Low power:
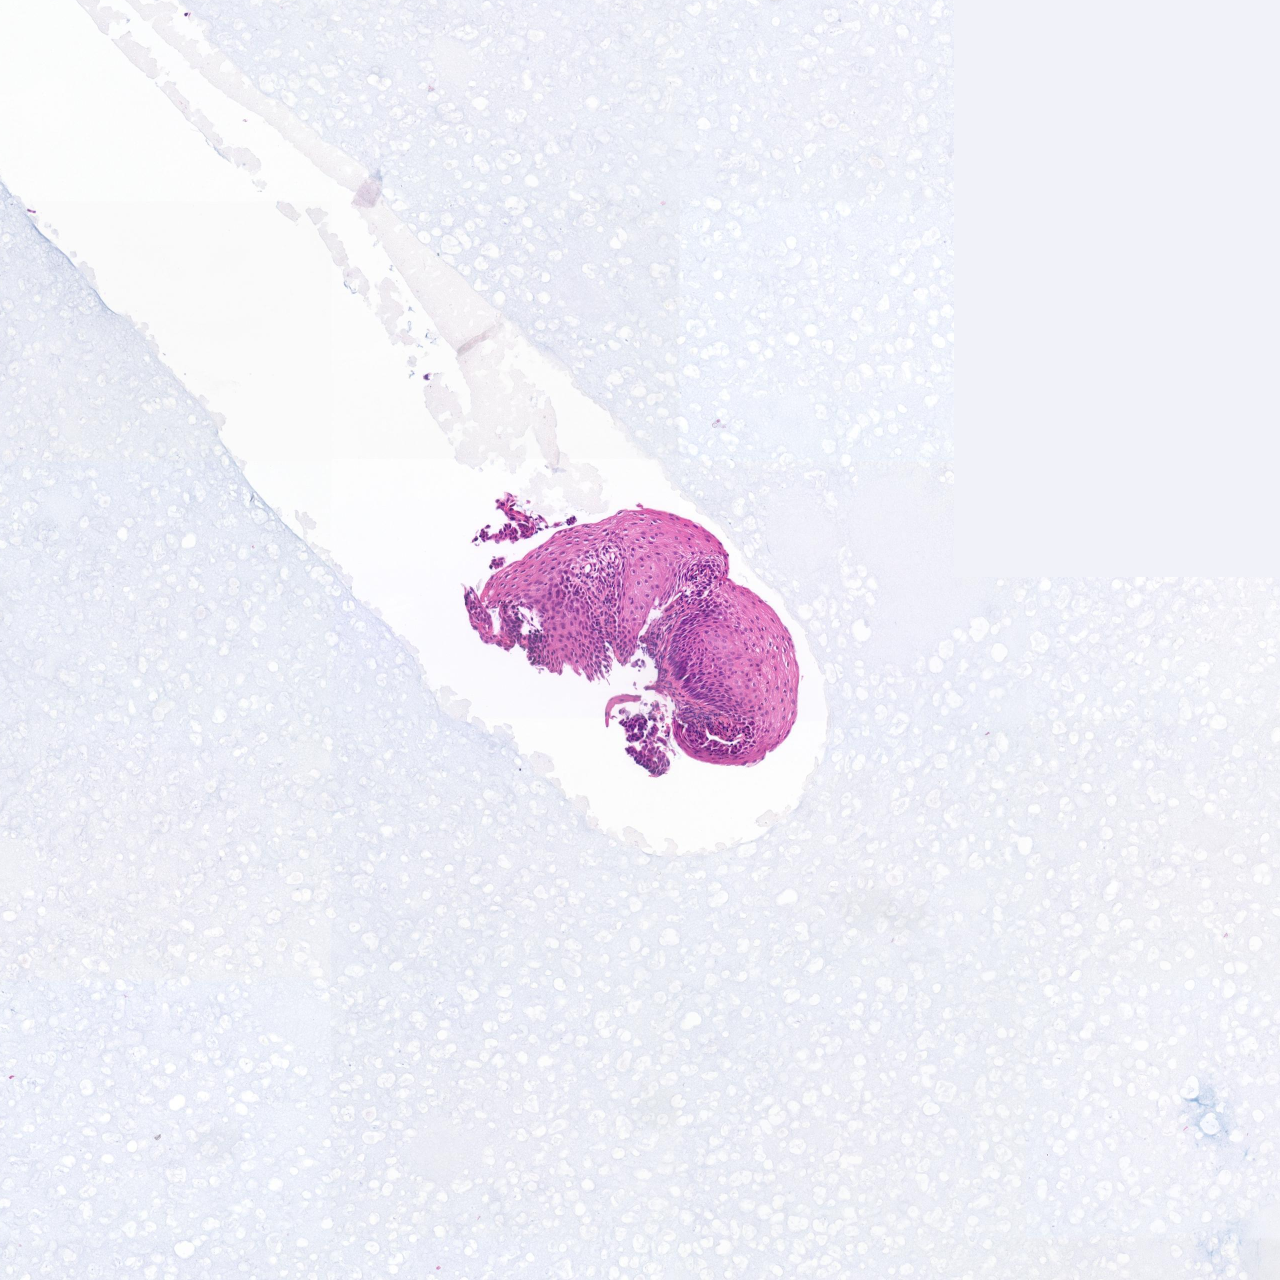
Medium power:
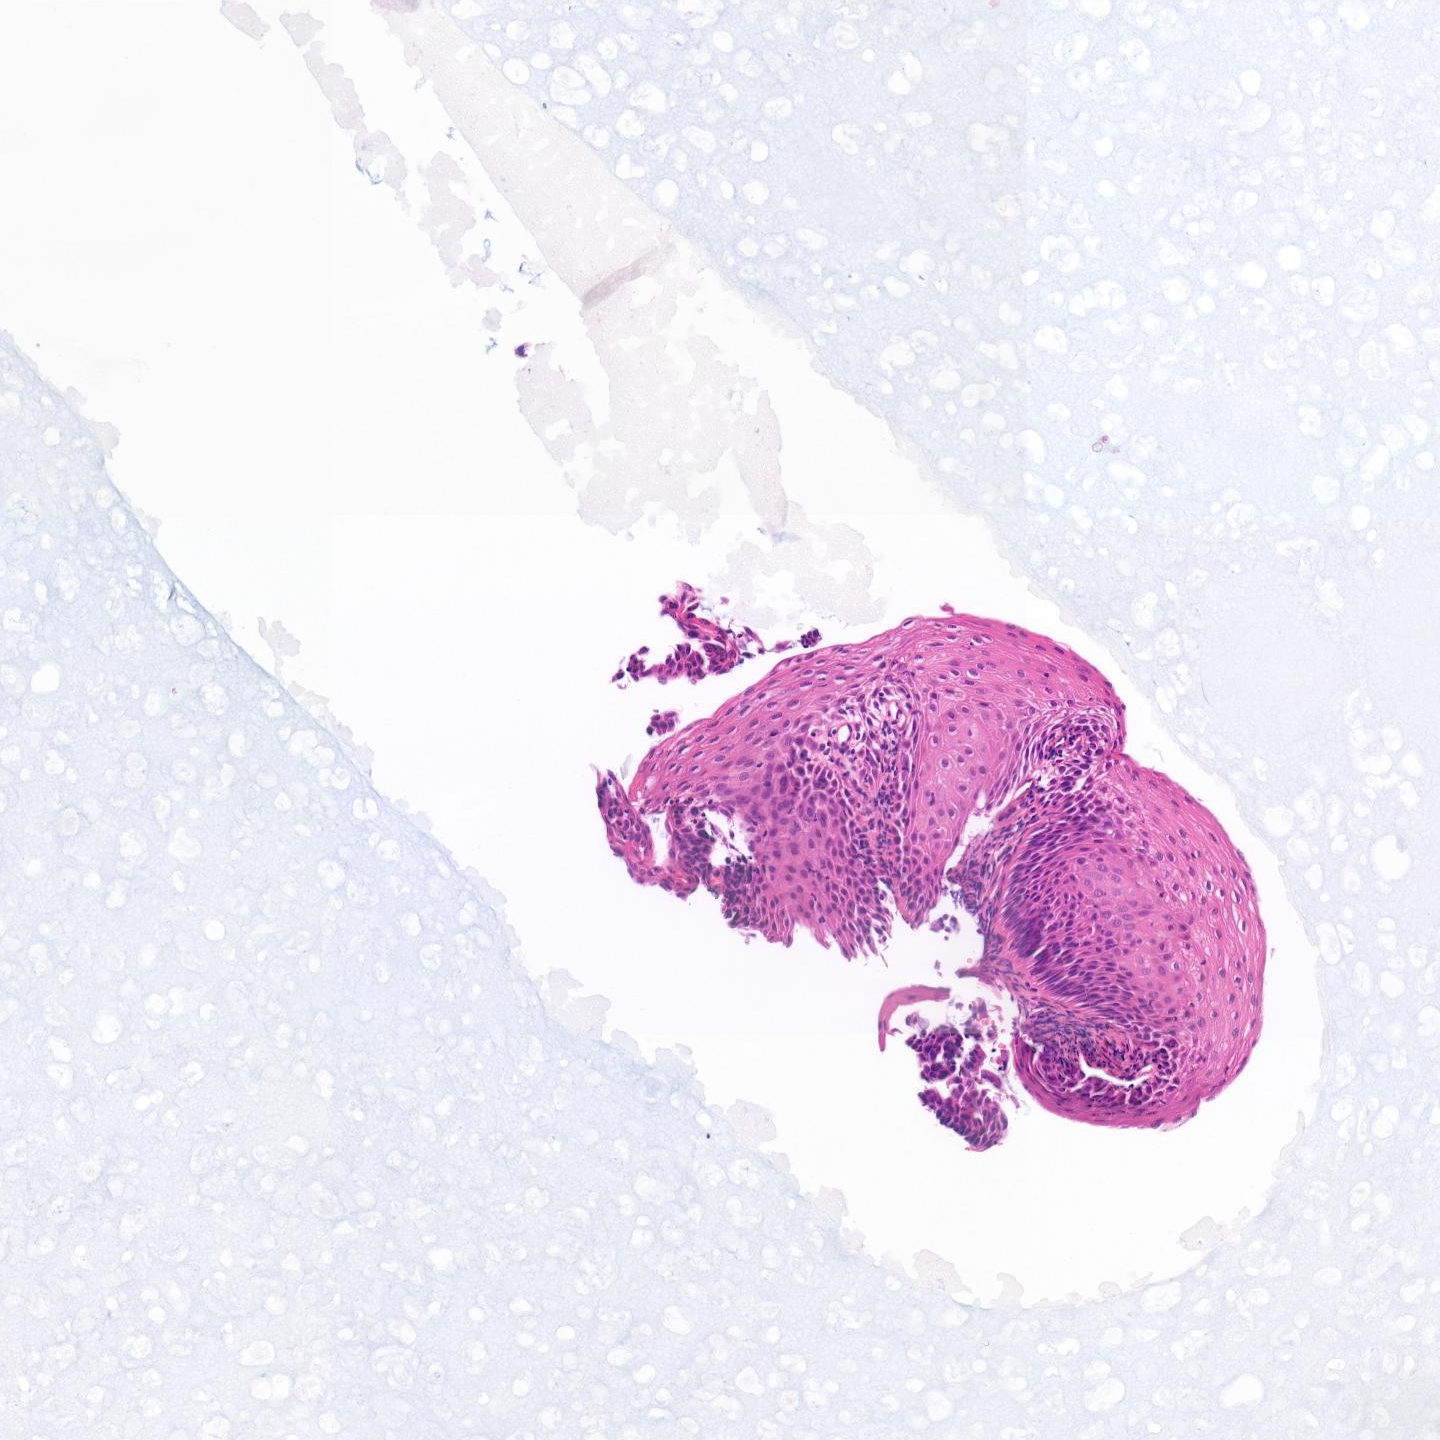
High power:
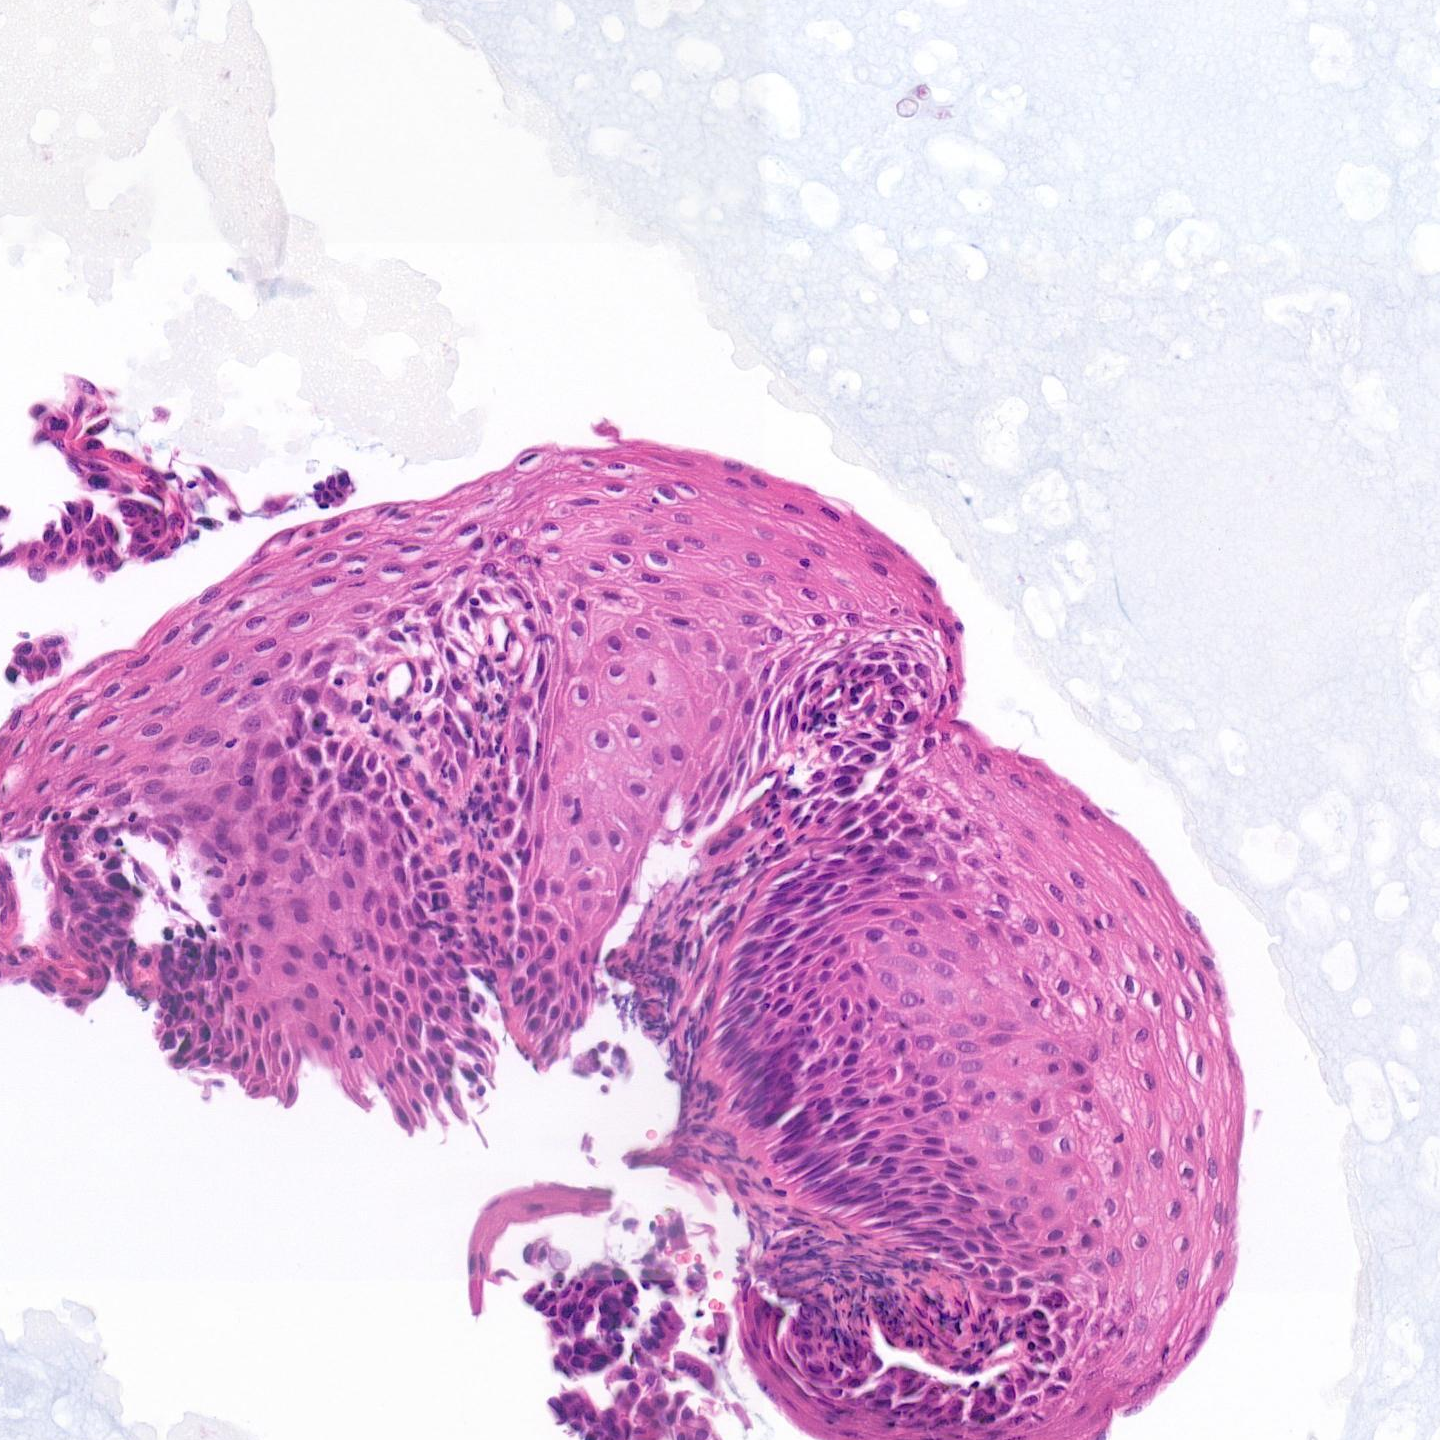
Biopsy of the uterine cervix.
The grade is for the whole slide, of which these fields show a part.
Most severe finding on the slide: benign.